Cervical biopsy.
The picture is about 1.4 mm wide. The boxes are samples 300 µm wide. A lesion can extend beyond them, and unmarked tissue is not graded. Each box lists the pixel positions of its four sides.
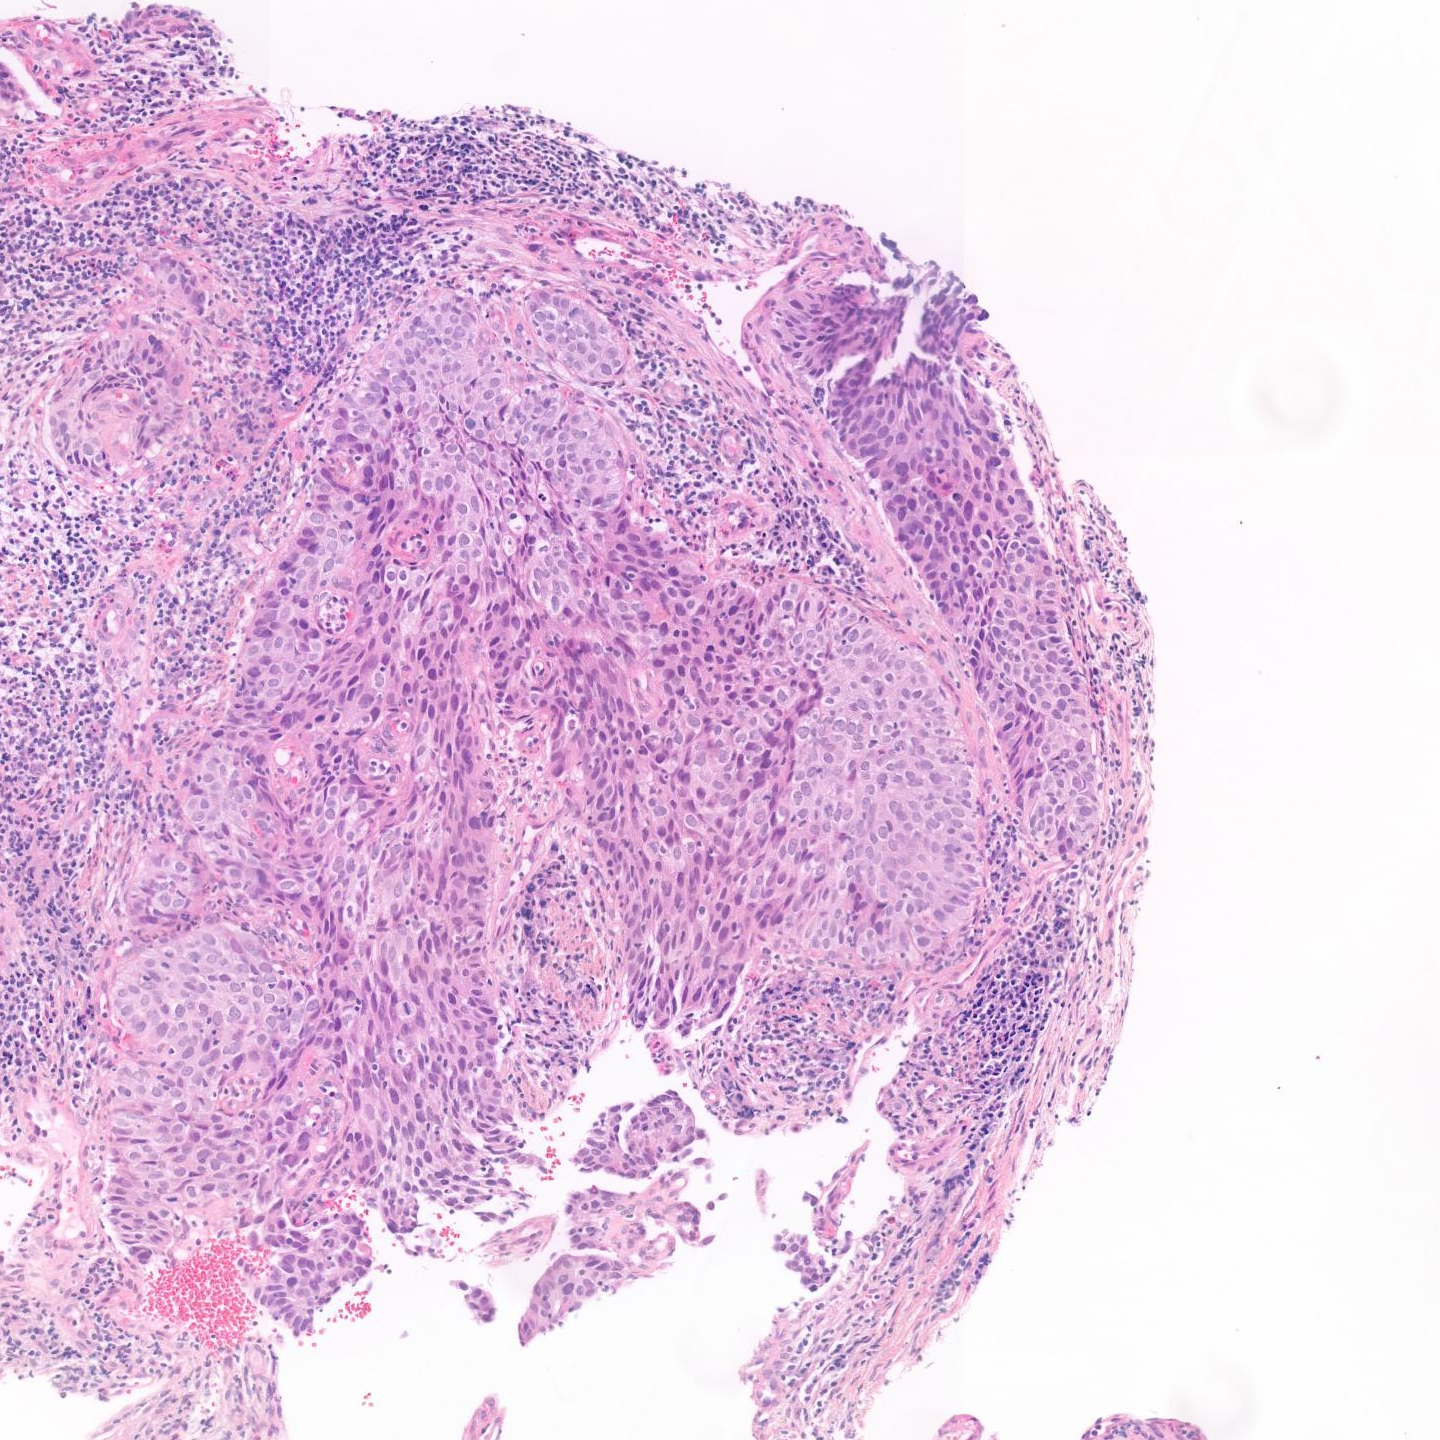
Invasive squamous carcinoma: left=1, top=117, right=310, bottom=427; left=514, top=386, right=823, bottom=696; left=12, top=683, right=321, bottom=993